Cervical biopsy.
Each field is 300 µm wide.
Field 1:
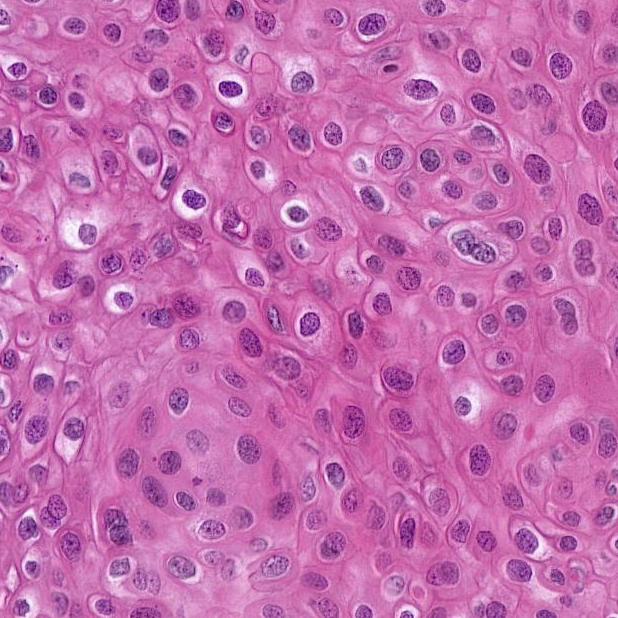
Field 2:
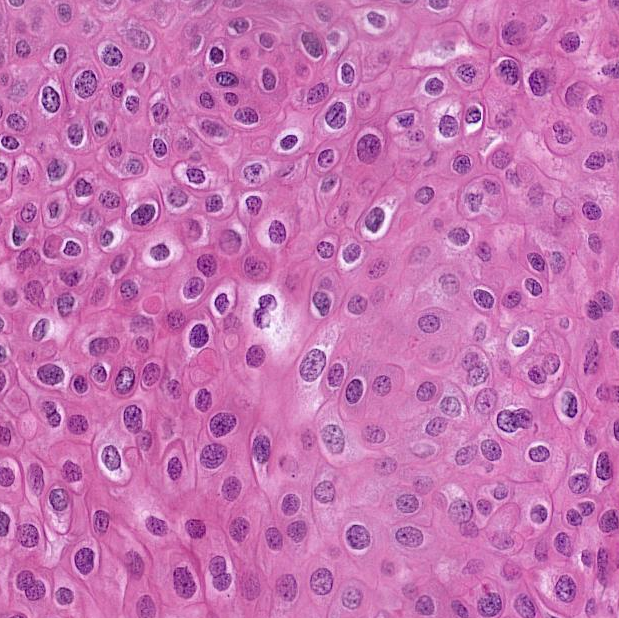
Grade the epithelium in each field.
Field 1: LSIL (low-grade squamous intraepithelial lesion).
Field 2: LSIL (low-grade squamous intraepithelial lesion).